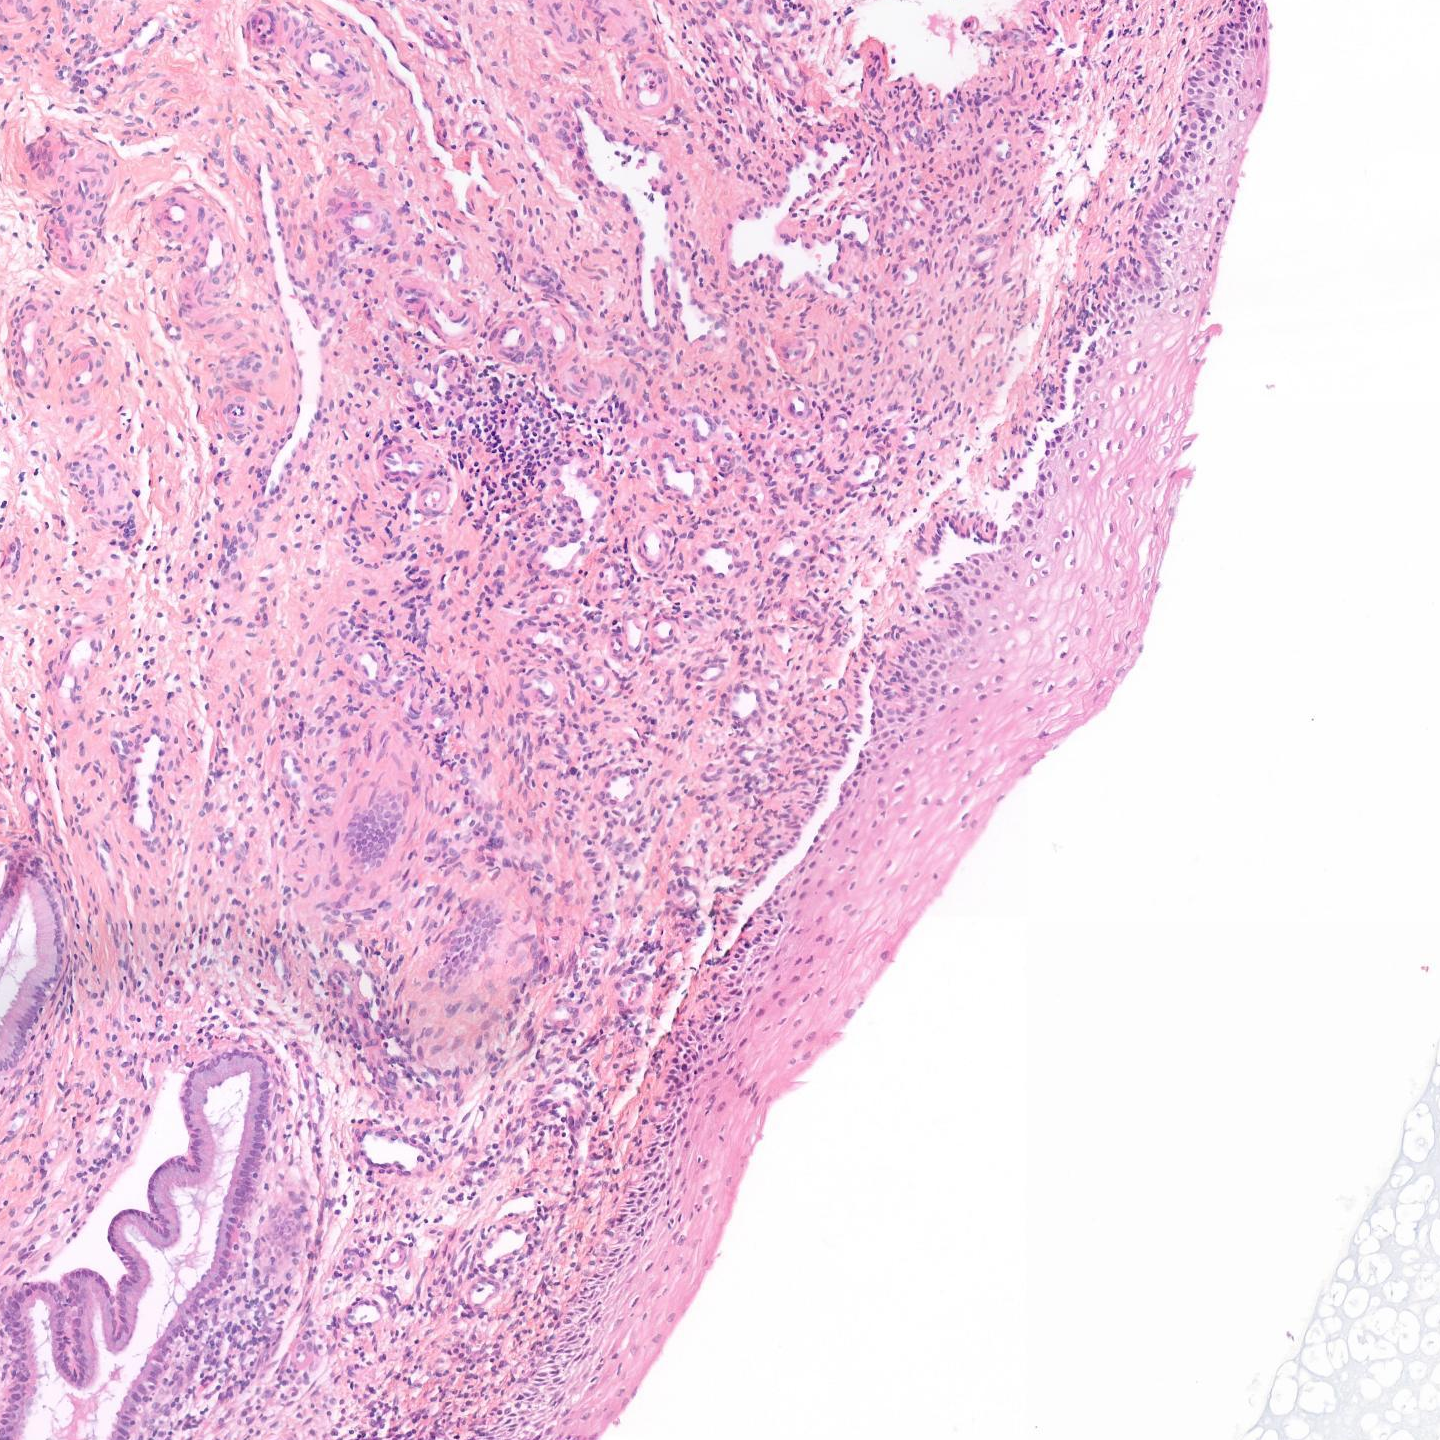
Biopsy of the uterine cervix.
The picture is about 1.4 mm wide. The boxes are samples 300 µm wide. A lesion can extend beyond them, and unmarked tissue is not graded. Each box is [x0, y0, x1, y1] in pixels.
Benign (normal or subnormal): [783, 478, 1092, 787]; [524, 931, 834, 1240]